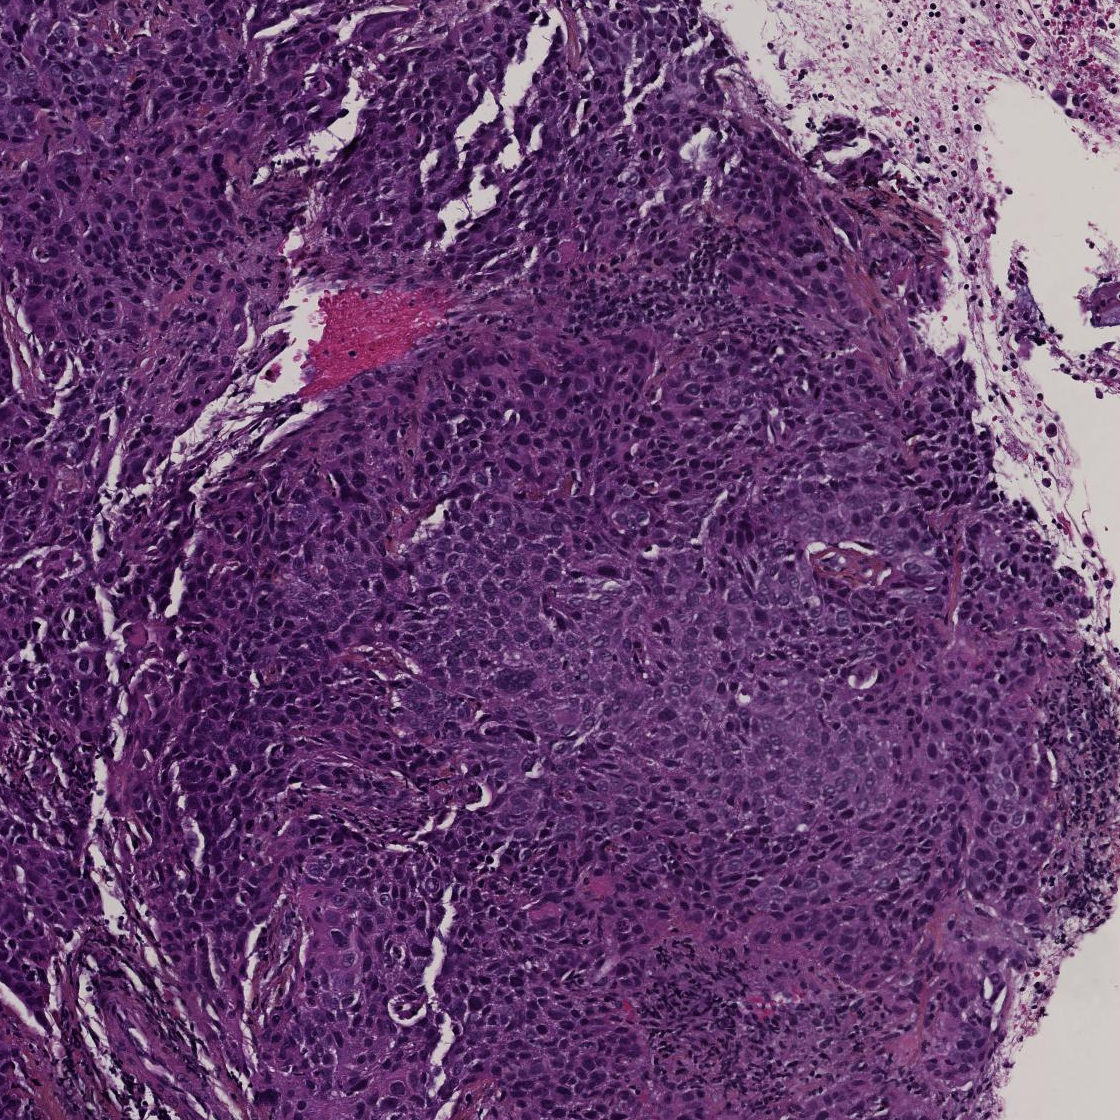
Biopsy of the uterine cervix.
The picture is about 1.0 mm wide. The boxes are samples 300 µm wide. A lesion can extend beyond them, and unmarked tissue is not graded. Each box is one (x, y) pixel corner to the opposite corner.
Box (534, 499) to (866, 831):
Invasive cancer (squamous carcinoma).